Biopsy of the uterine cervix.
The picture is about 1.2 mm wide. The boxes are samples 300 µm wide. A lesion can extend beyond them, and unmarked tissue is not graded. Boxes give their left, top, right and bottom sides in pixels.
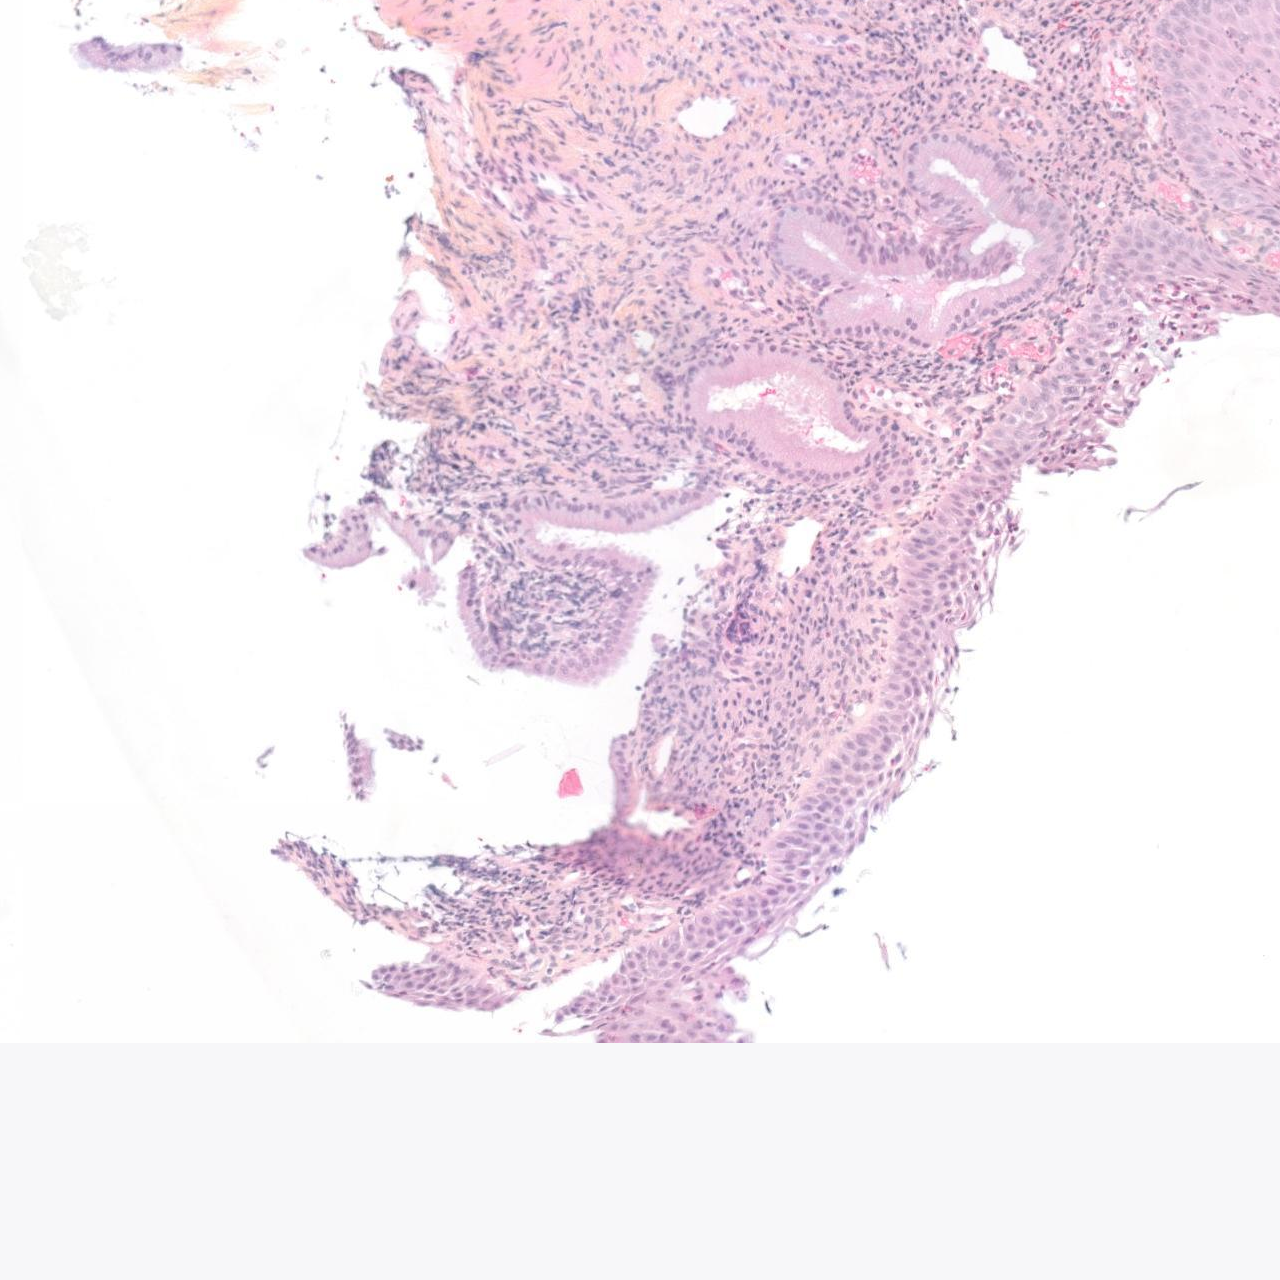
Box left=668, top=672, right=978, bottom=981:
Benign (normal or subnormal).
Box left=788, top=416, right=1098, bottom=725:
Benign (normal or subnormal).